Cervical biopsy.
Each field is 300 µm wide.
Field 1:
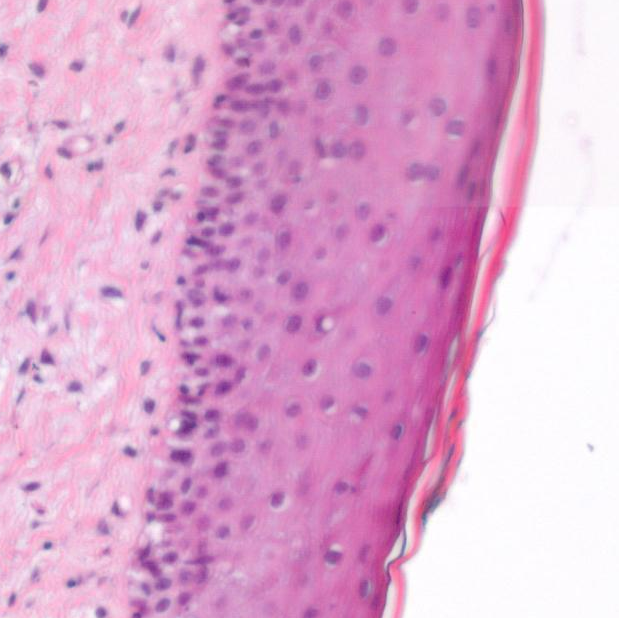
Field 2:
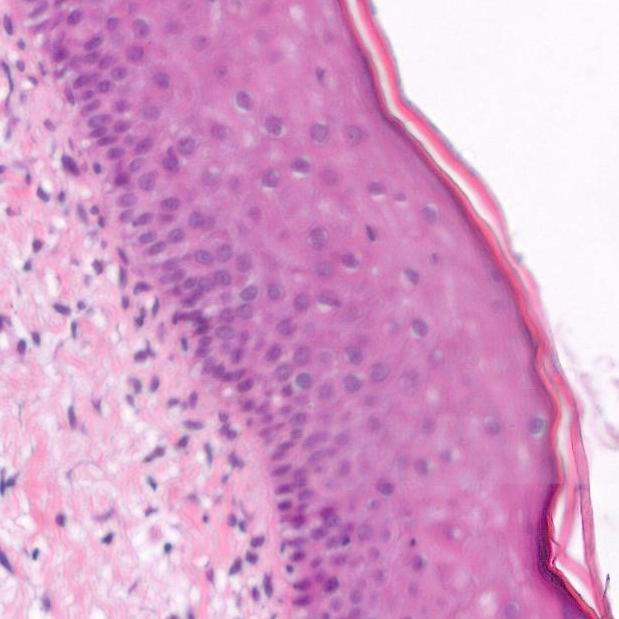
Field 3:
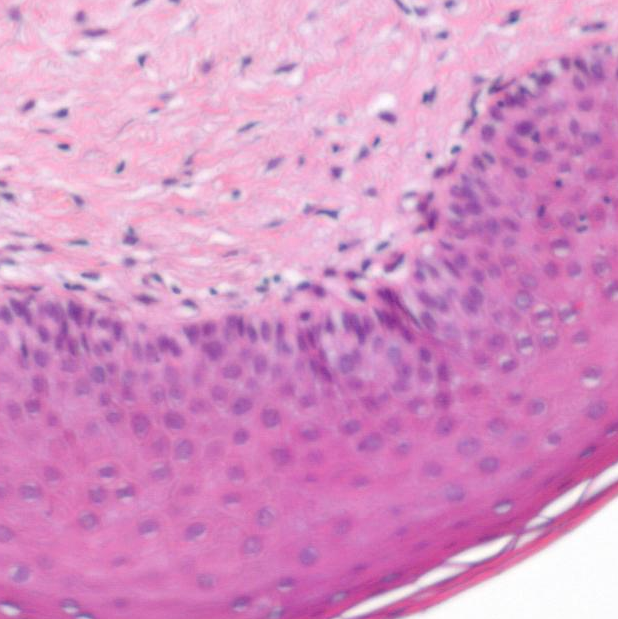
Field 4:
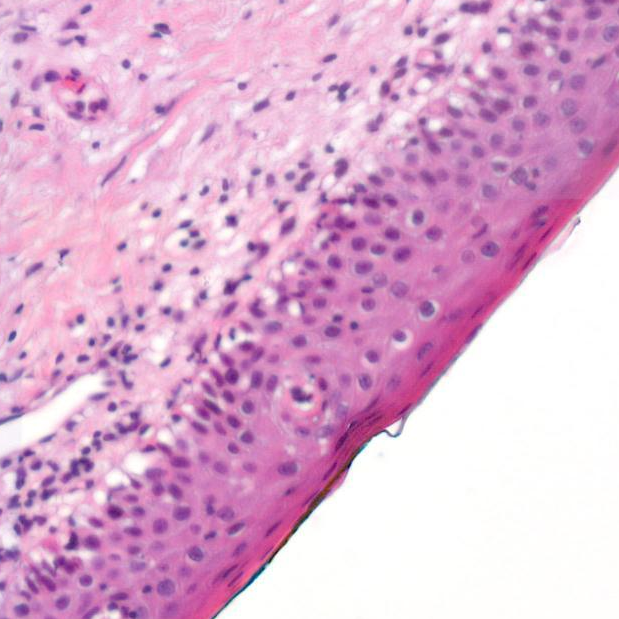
Field 1: benign (normal or subnormal).
Field 2: benign (normal or subnormal).
Field 3: benign (normal or subnormal).
Field 4: benign (normal or subnormal).